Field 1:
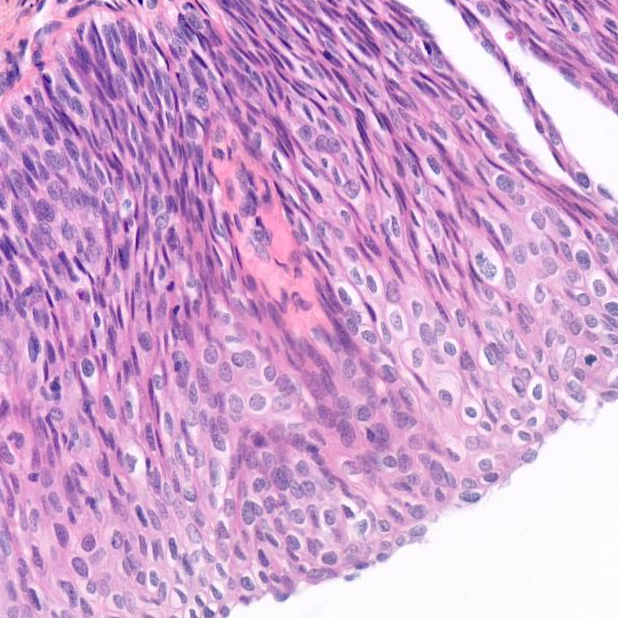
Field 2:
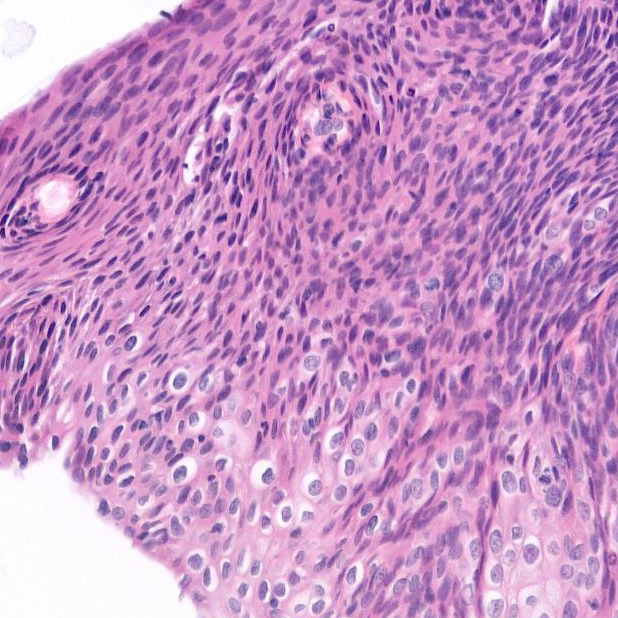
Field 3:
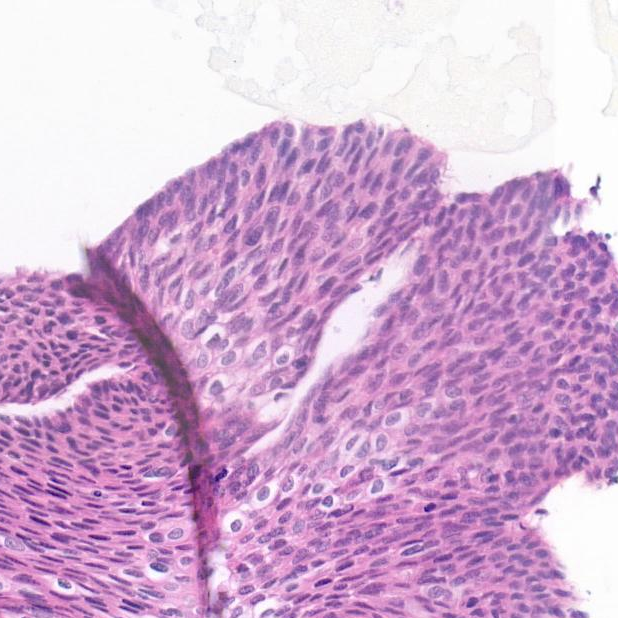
Biopsy of the uterine cervix.
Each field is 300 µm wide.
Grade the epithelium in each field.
Field 1: HSIL (high-grade squamous intraepithelial lesion).
Field 2: HSIL (high-grade squamous intraepithelial lesion).
Field 3: HSIL (high-grade squamous intraepithelial lesion).